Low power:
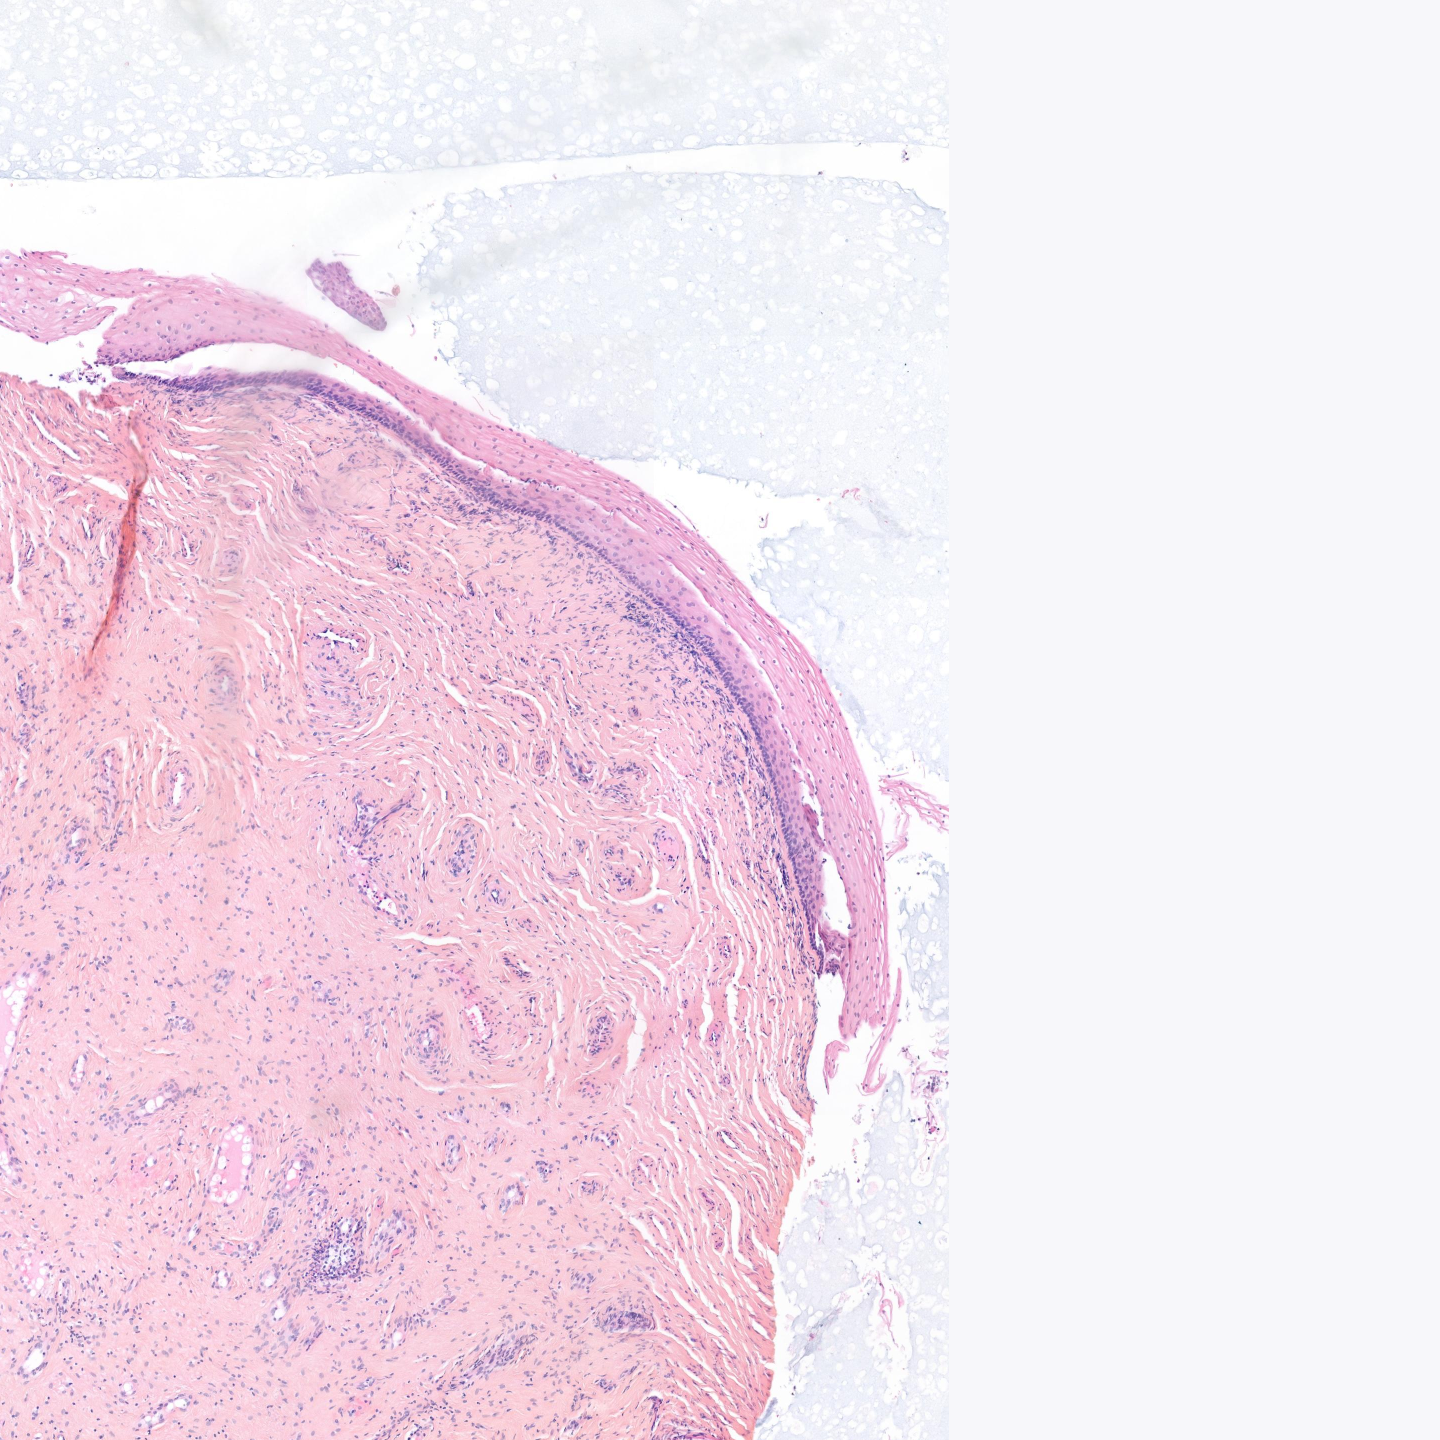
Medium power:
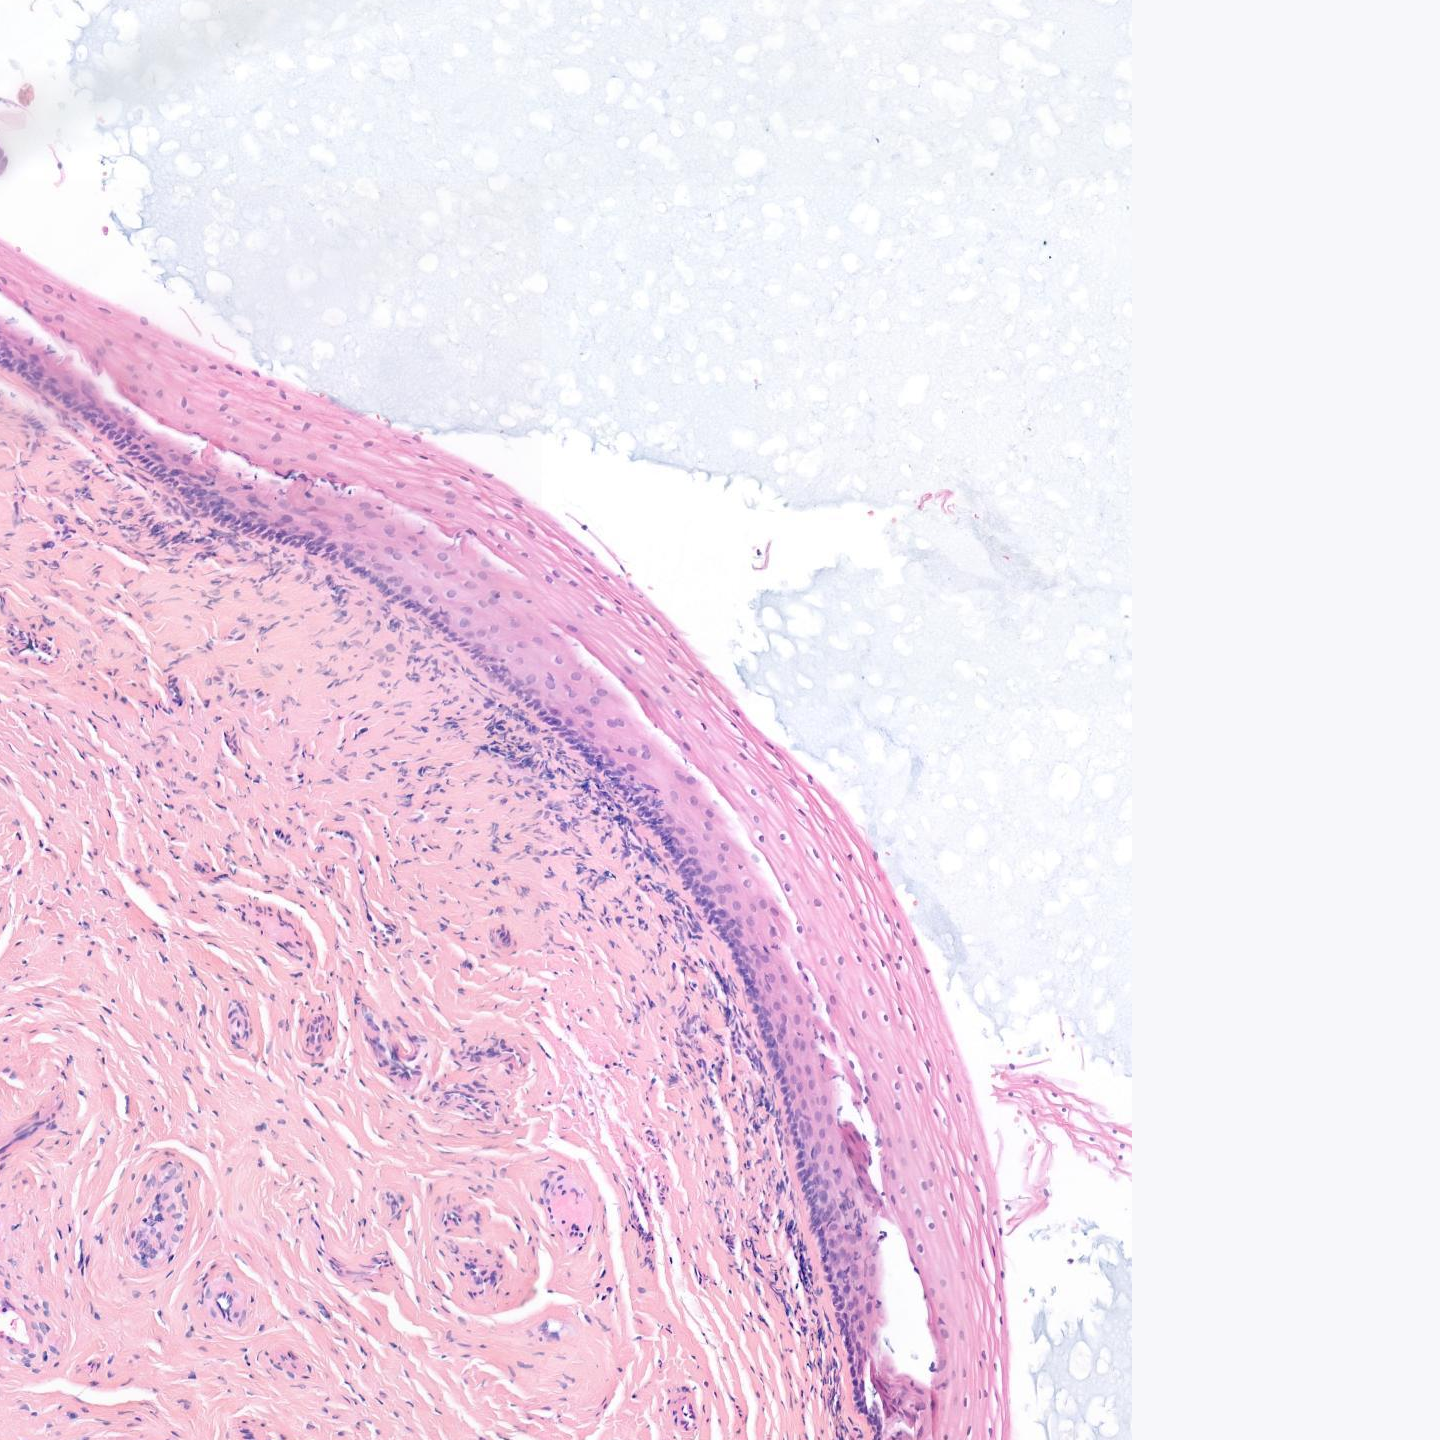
Cervical biopsy.
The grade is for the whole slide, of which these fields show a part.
Slide grade: benign (normal or subnormal).